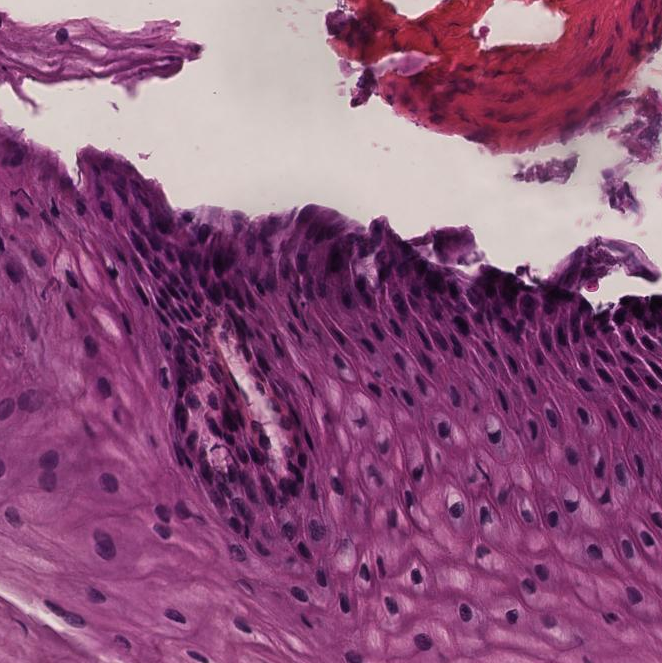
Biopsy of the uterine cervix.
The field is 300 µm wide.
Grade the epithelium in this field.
Benign (normal or subnormal).